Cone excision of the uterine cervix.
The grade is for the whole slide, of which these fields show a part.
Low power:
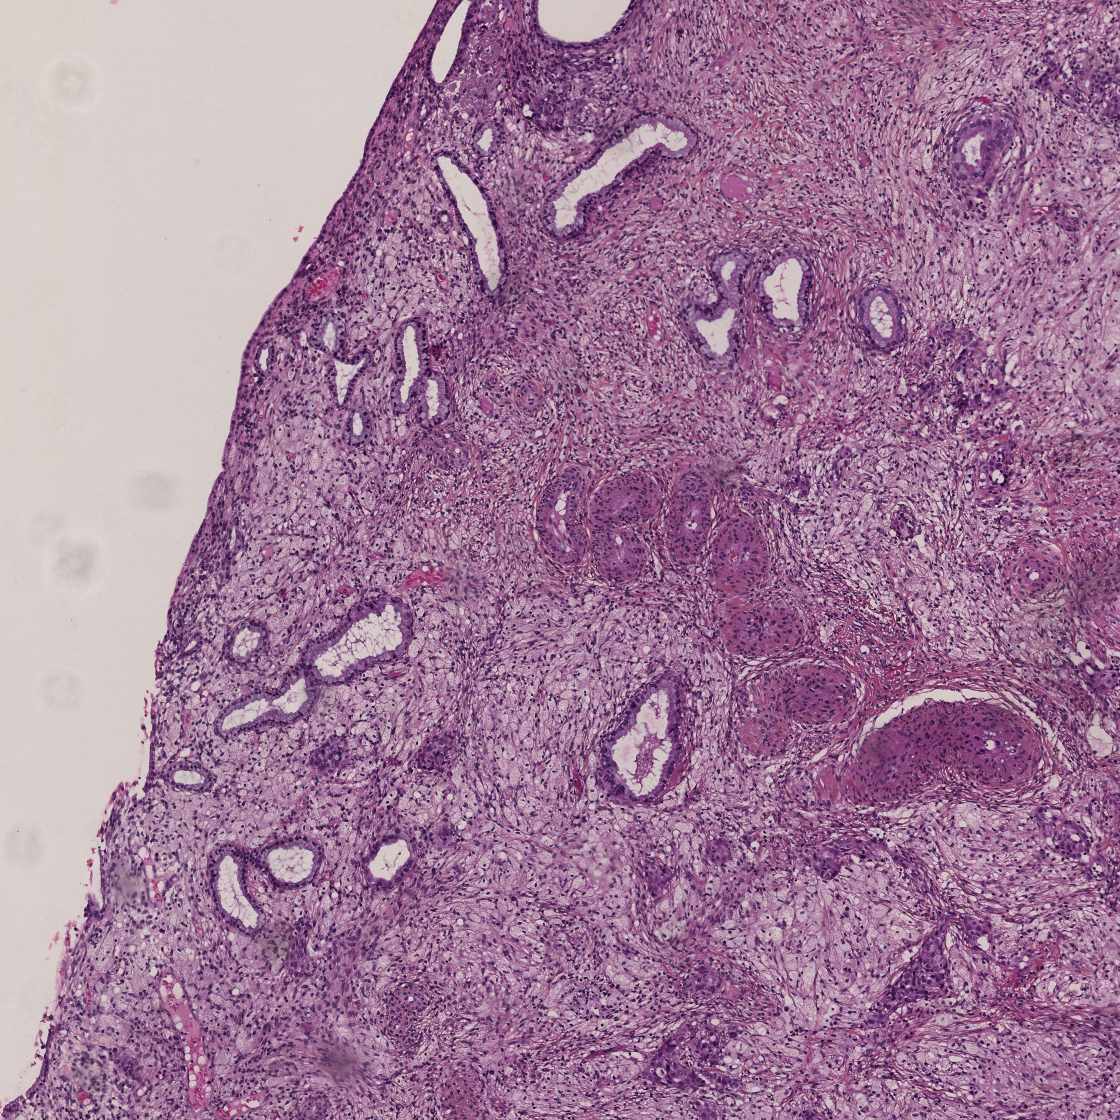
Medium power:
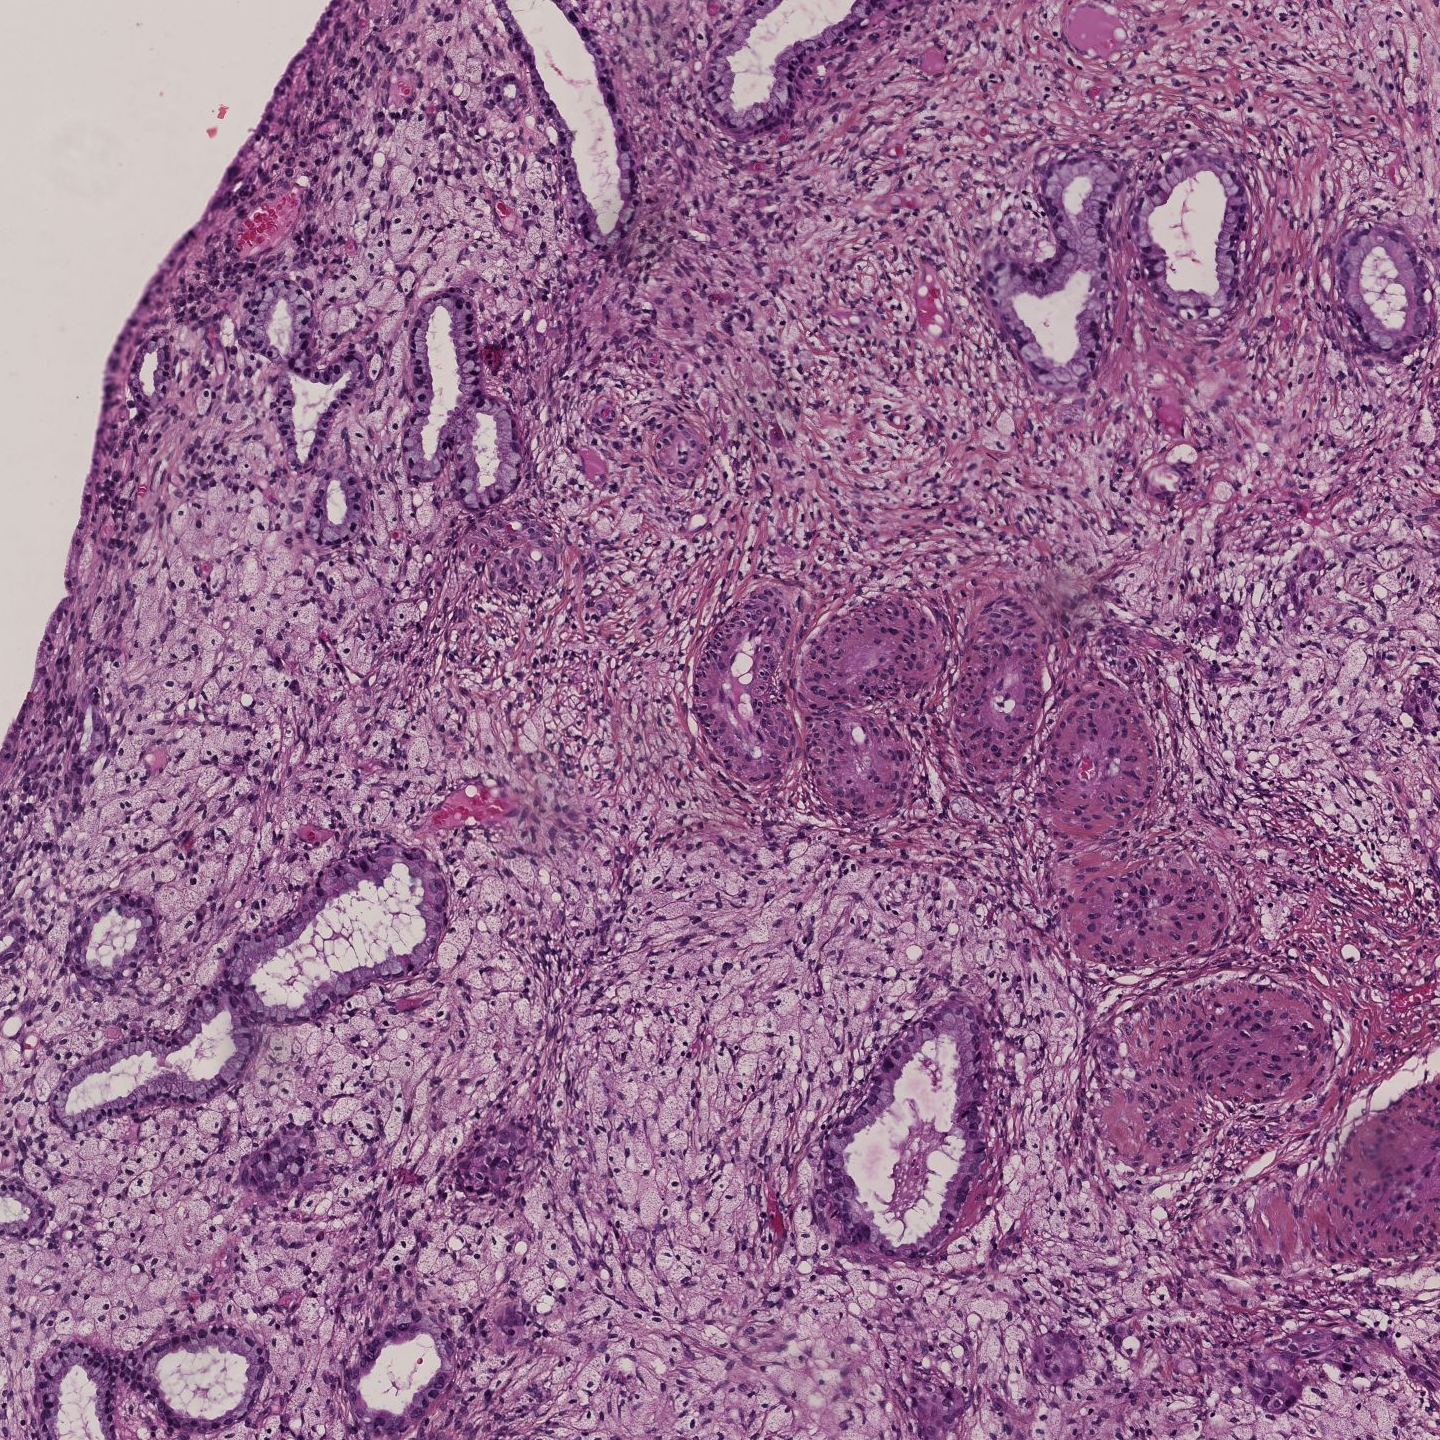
Most severe finding on the slide: invasive cancer (squamous carcinoma).